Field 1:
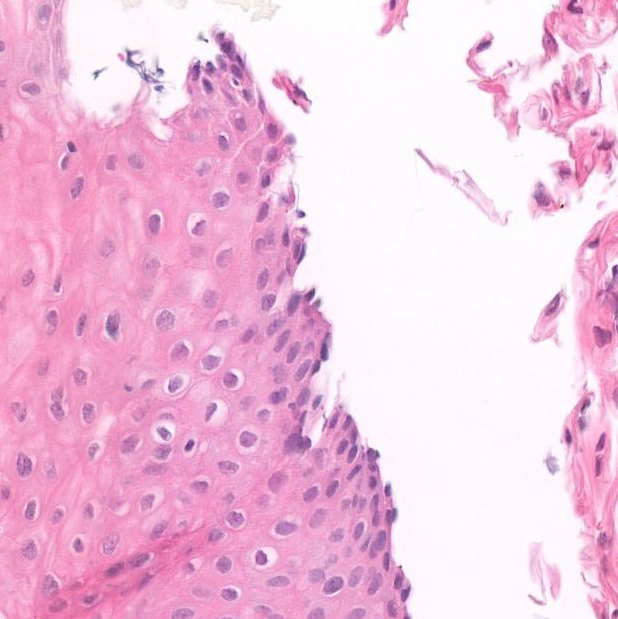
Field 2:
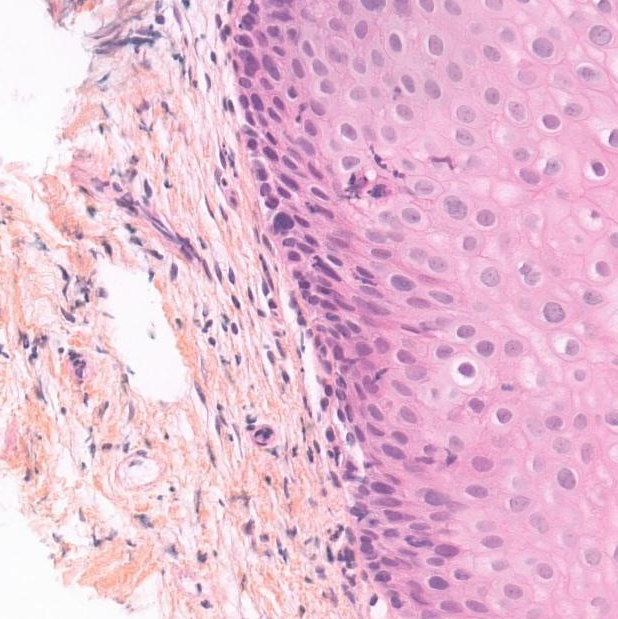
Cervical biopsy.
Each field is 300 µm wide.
Field 1: low-grade squamous intraepithelial lesion.
Field 2: benign (normal or subnormal).